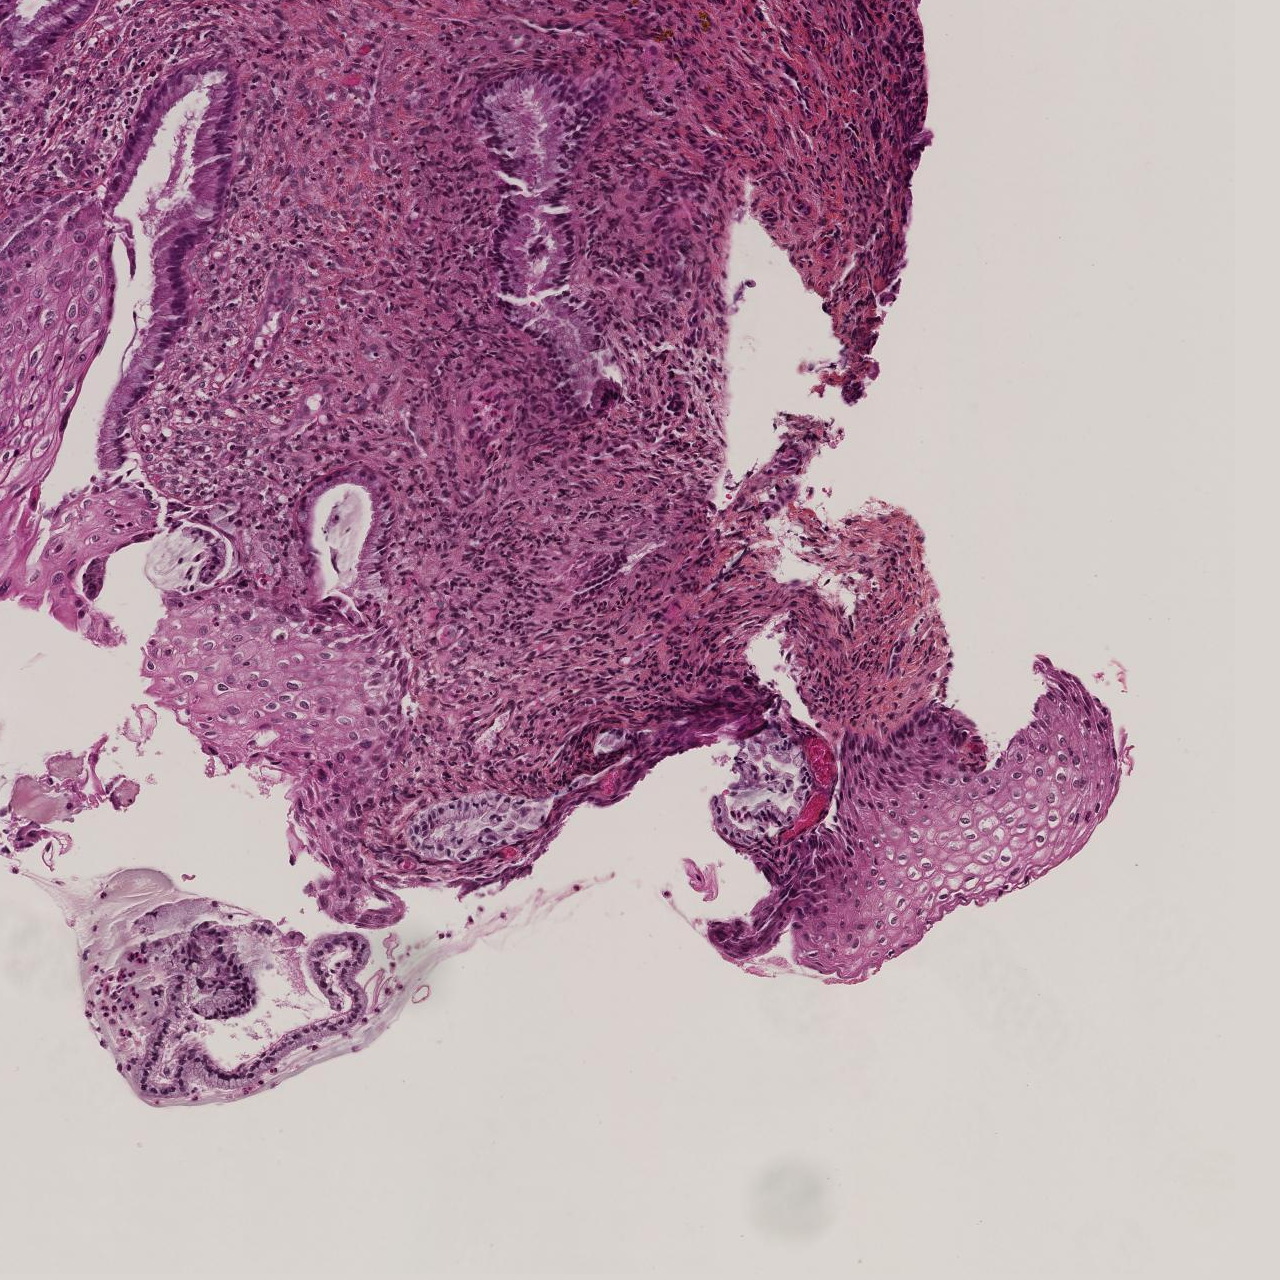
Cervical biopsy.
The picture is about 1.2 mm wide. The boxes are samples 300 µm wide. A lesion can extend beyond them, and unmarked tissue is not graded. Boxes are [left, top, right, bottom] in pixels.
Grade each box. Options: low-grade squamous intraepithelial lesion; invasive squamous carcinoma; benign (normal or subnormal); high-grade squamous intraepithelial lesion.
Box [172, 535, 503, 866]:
Low-grade squamous intraepithelial lesion.
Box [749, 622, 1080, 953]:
Benign (normal or subnormal).